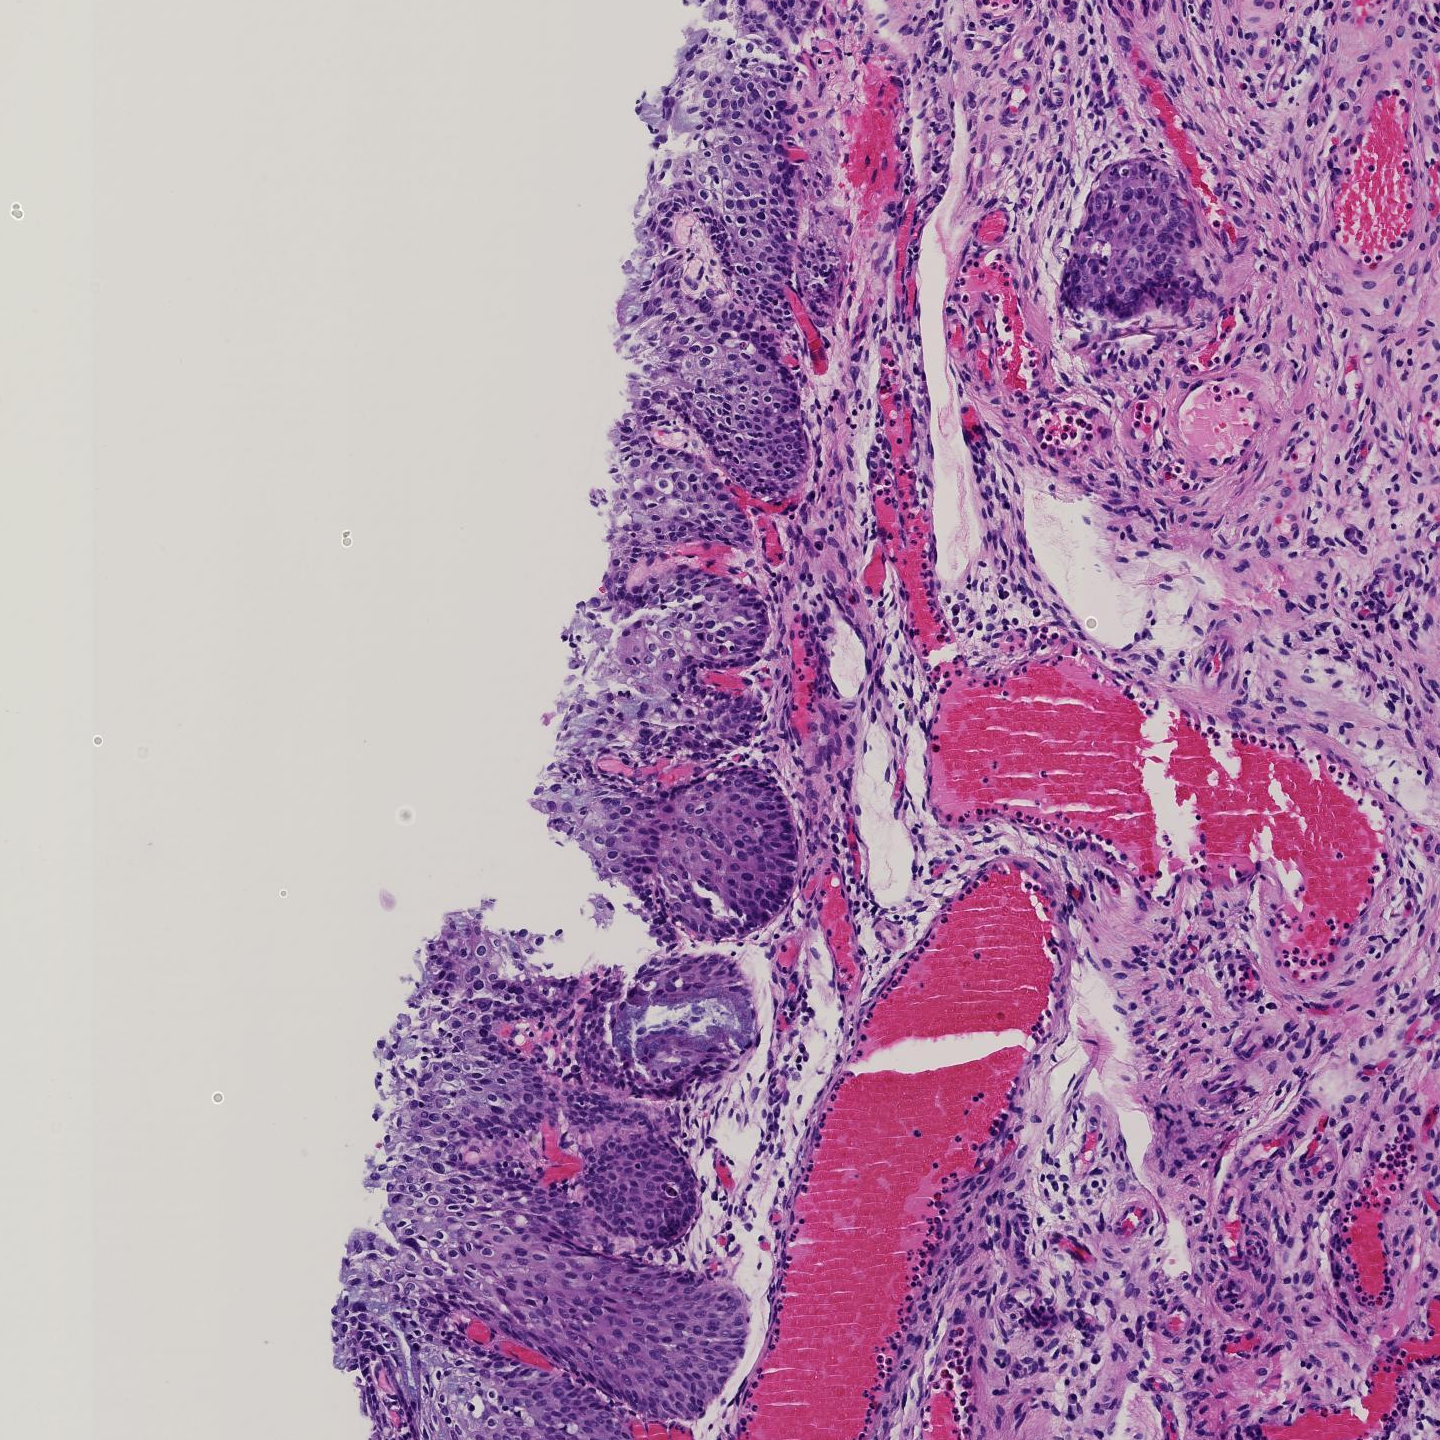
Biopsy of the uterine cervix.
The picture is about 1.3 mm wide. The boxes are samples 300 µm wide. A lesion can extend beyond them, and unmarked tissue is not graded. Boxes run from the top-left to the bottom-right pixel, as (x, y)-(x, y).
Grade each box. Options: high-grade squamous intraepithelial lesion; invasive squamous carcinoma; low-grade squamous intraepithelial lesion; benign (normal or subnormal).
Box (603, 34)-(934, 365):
High-grade squamous intraepithelial lesion.
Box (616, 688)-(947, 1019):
High-grade squamous intraepithelial lesion.
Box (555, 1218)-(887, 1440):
High-grade squamous intraepithelial lesion.